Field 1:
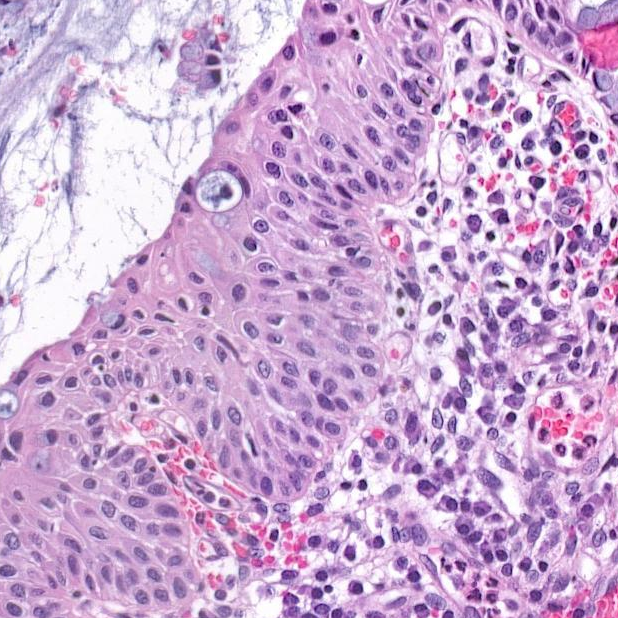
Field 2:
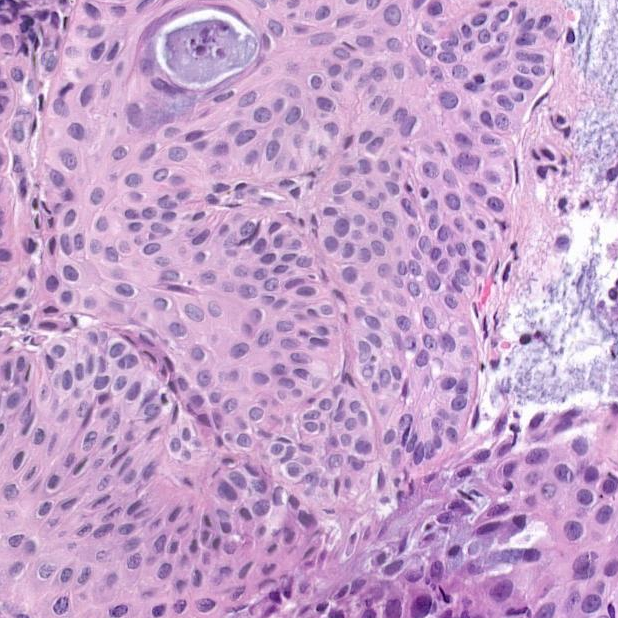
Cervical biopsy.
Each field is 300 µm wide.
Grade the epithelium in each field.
Field 1: benign (normal or subnormal).
Field 2: benign (normal or subnormal).